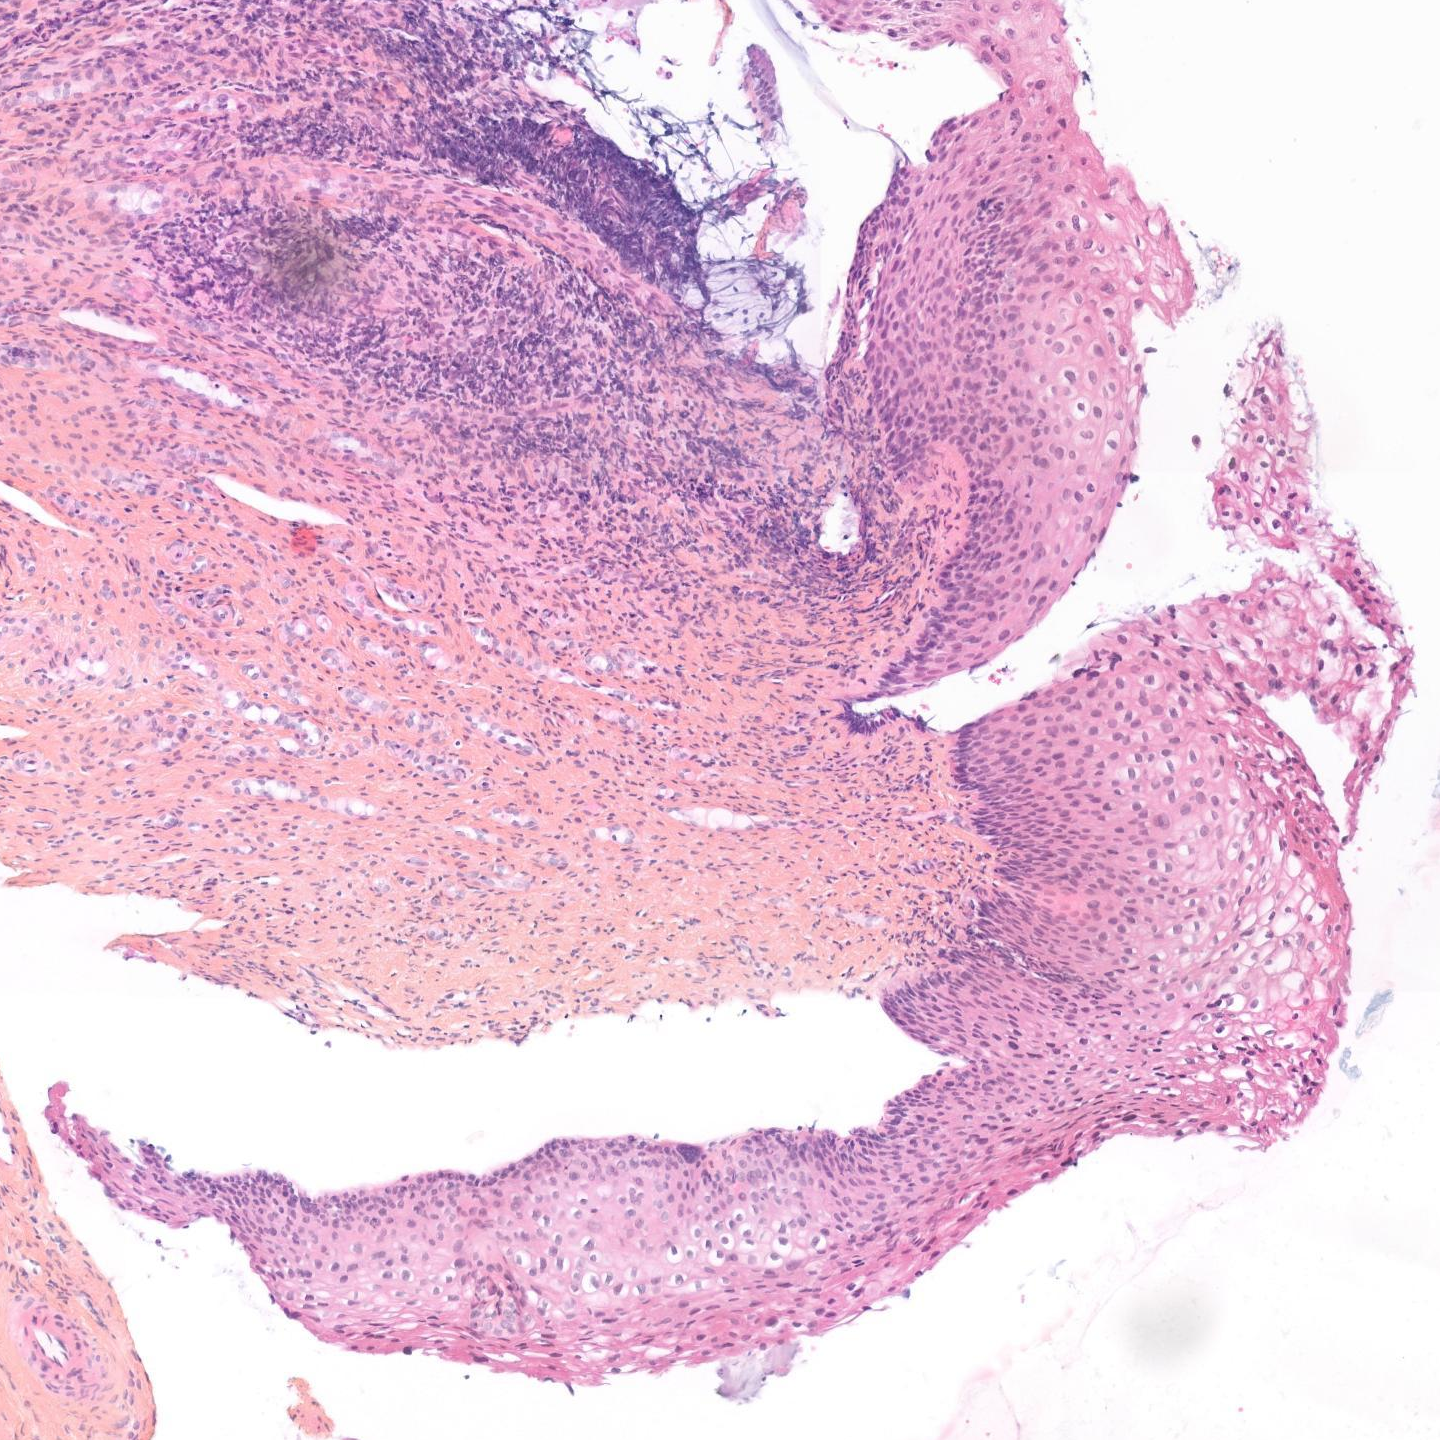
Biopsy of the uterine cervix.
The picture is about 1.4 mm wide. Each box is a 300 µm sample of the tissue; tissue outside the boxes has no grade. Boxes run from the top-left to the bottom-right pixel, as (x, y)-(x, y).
LSIL (low-grade squamous intraepithelial lesion): (868, 131)-(1178, 440); (948, 715)-(1258, 1024); (447, 989)-(756, 1298)